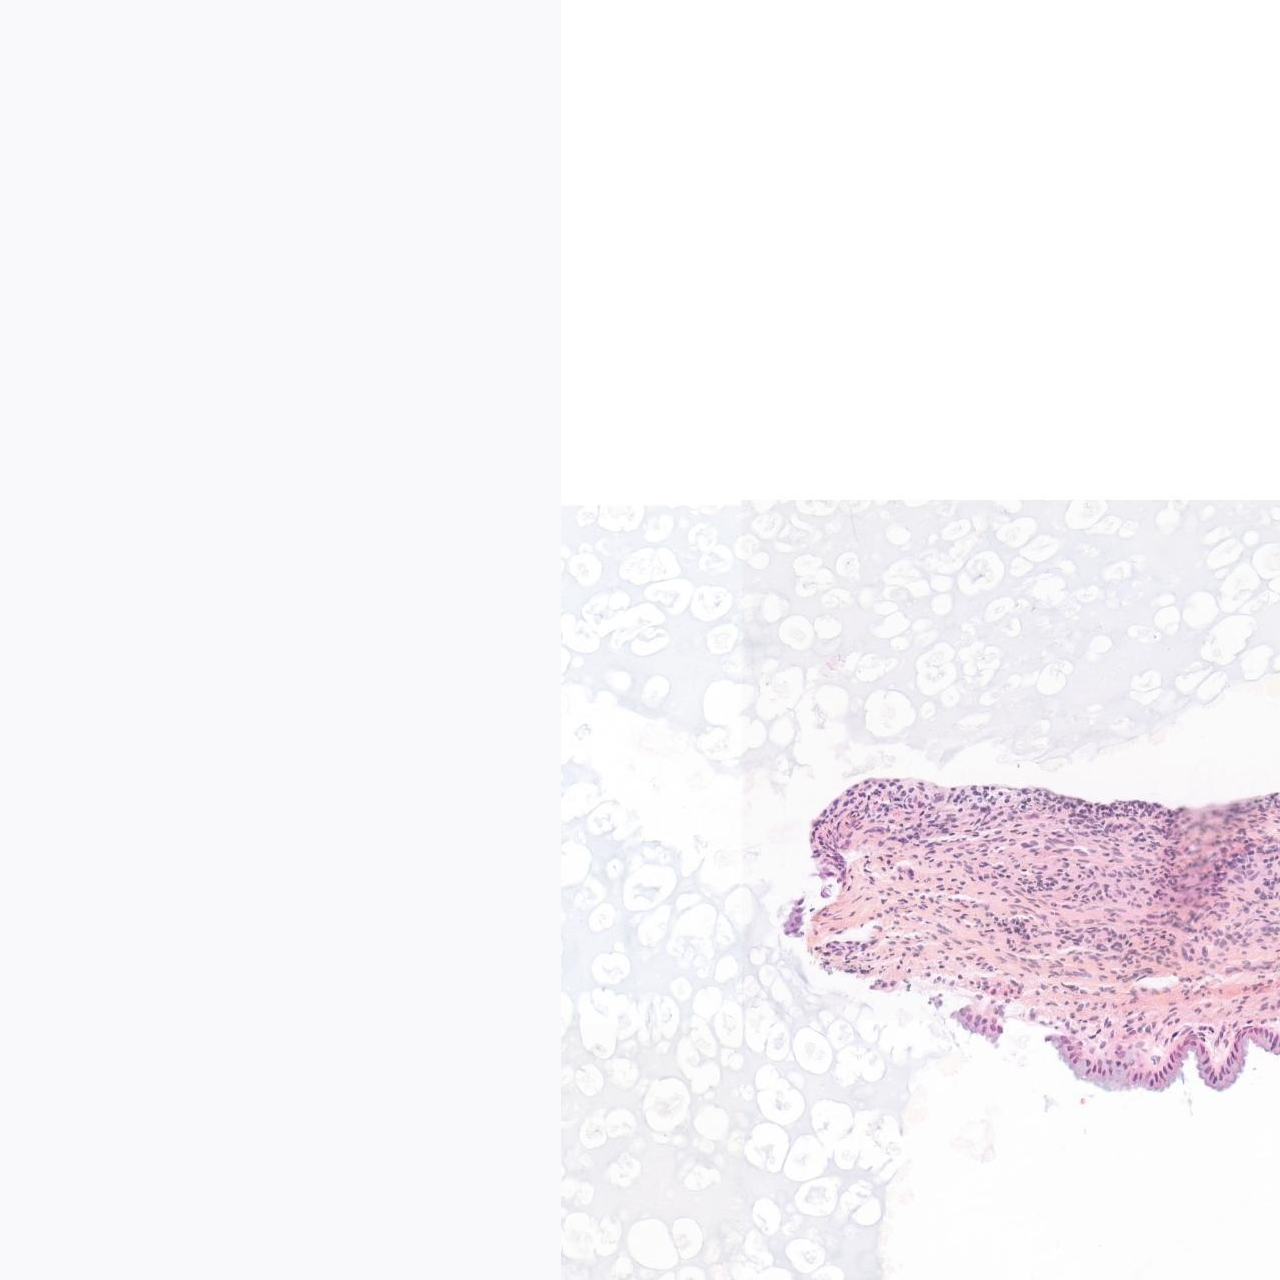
Biopsy of the uterine cervix.
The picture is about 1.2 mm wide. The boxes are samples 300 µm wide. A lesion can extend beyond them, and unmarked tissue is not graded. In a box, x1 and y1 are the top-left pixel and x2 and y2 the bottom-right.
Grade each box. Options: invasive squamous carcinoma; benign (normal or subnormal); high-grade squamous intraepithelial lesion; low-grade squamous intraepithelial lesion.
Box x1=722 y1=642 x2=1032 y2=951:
High-grade squamous intraepithelial lesion.